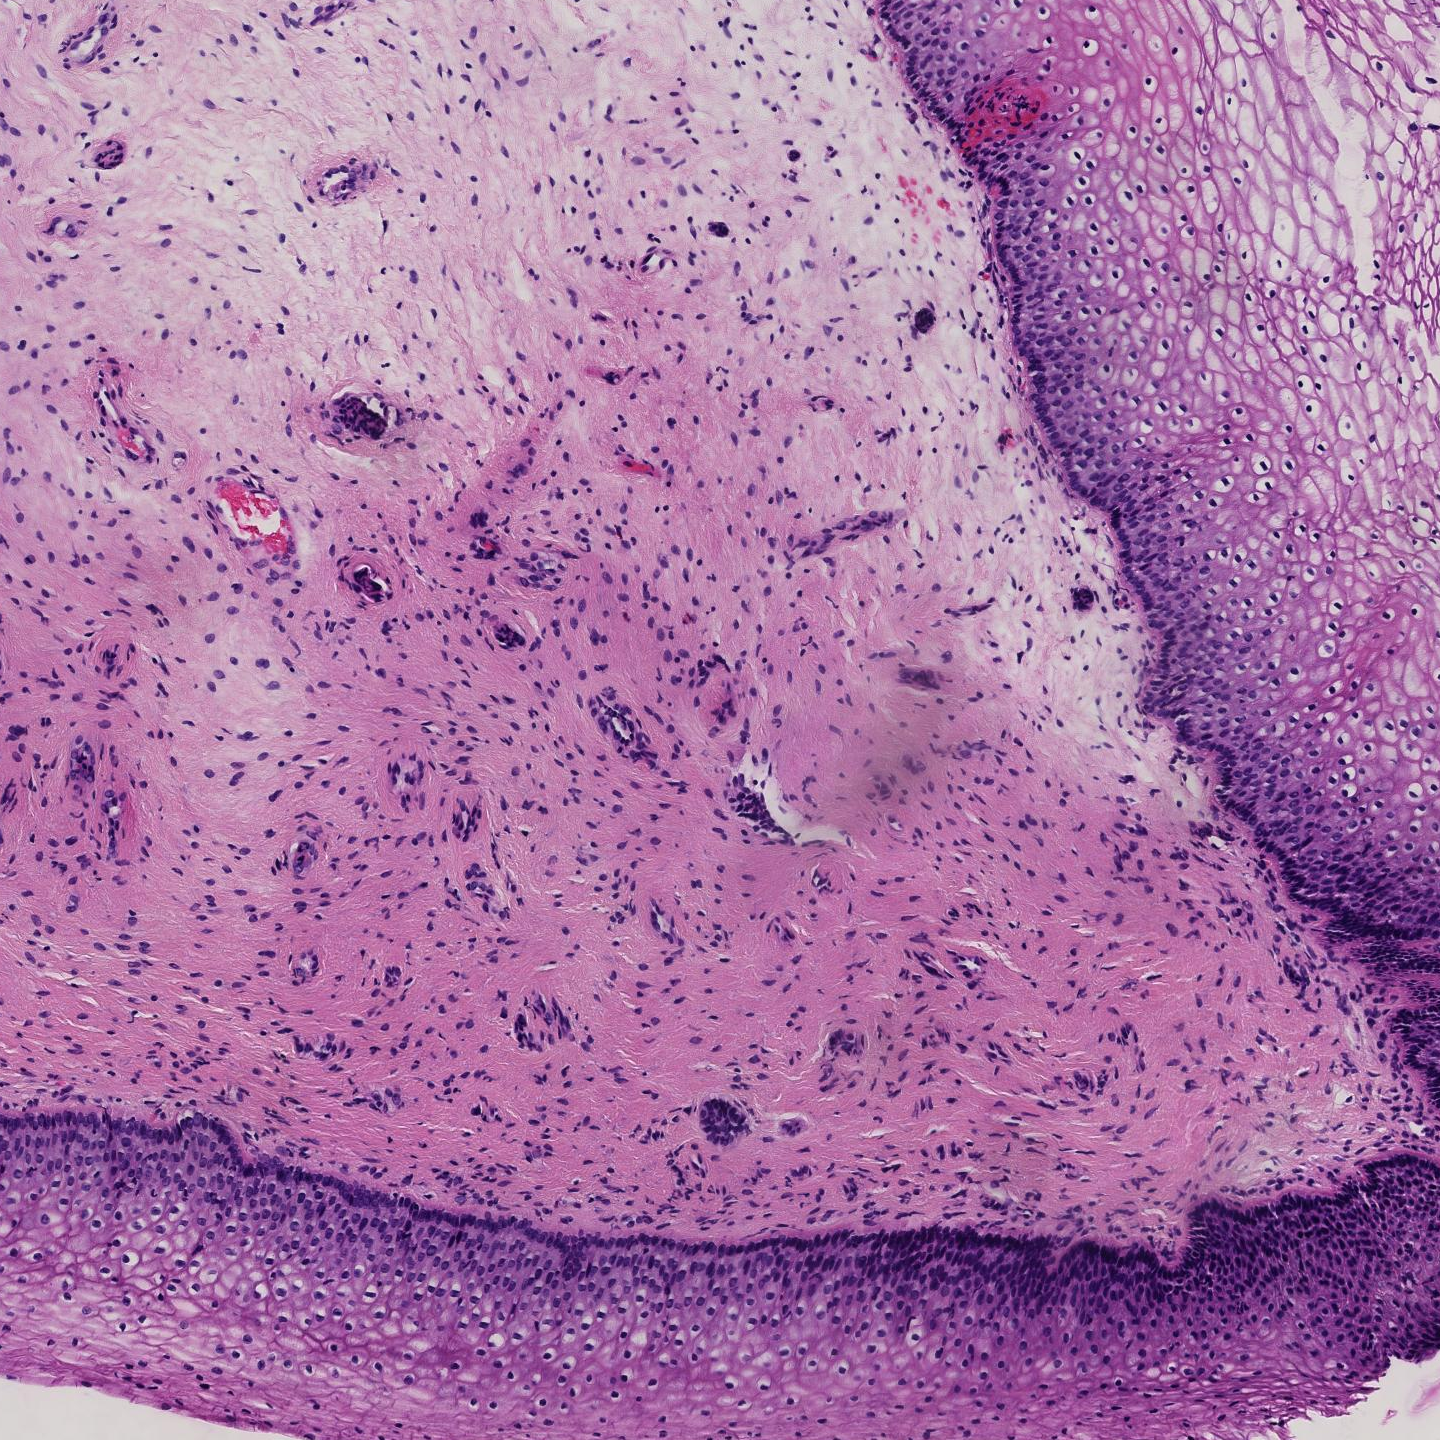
Biopsy of the uterine cervix.
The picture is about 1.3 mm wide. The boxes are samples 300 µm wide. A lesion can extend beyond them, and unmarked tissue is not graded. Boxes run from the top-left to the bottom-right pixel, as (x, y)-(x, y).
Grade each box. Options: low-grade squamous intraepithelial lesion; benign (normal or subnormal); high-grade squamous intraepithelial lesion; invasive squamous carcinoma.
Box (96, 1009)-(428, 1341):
Benign (normal or subnormal).
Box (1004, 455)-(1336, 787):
Benign (normal or subnormal).
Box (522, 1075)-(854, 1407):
Benign (normal or subnormal).